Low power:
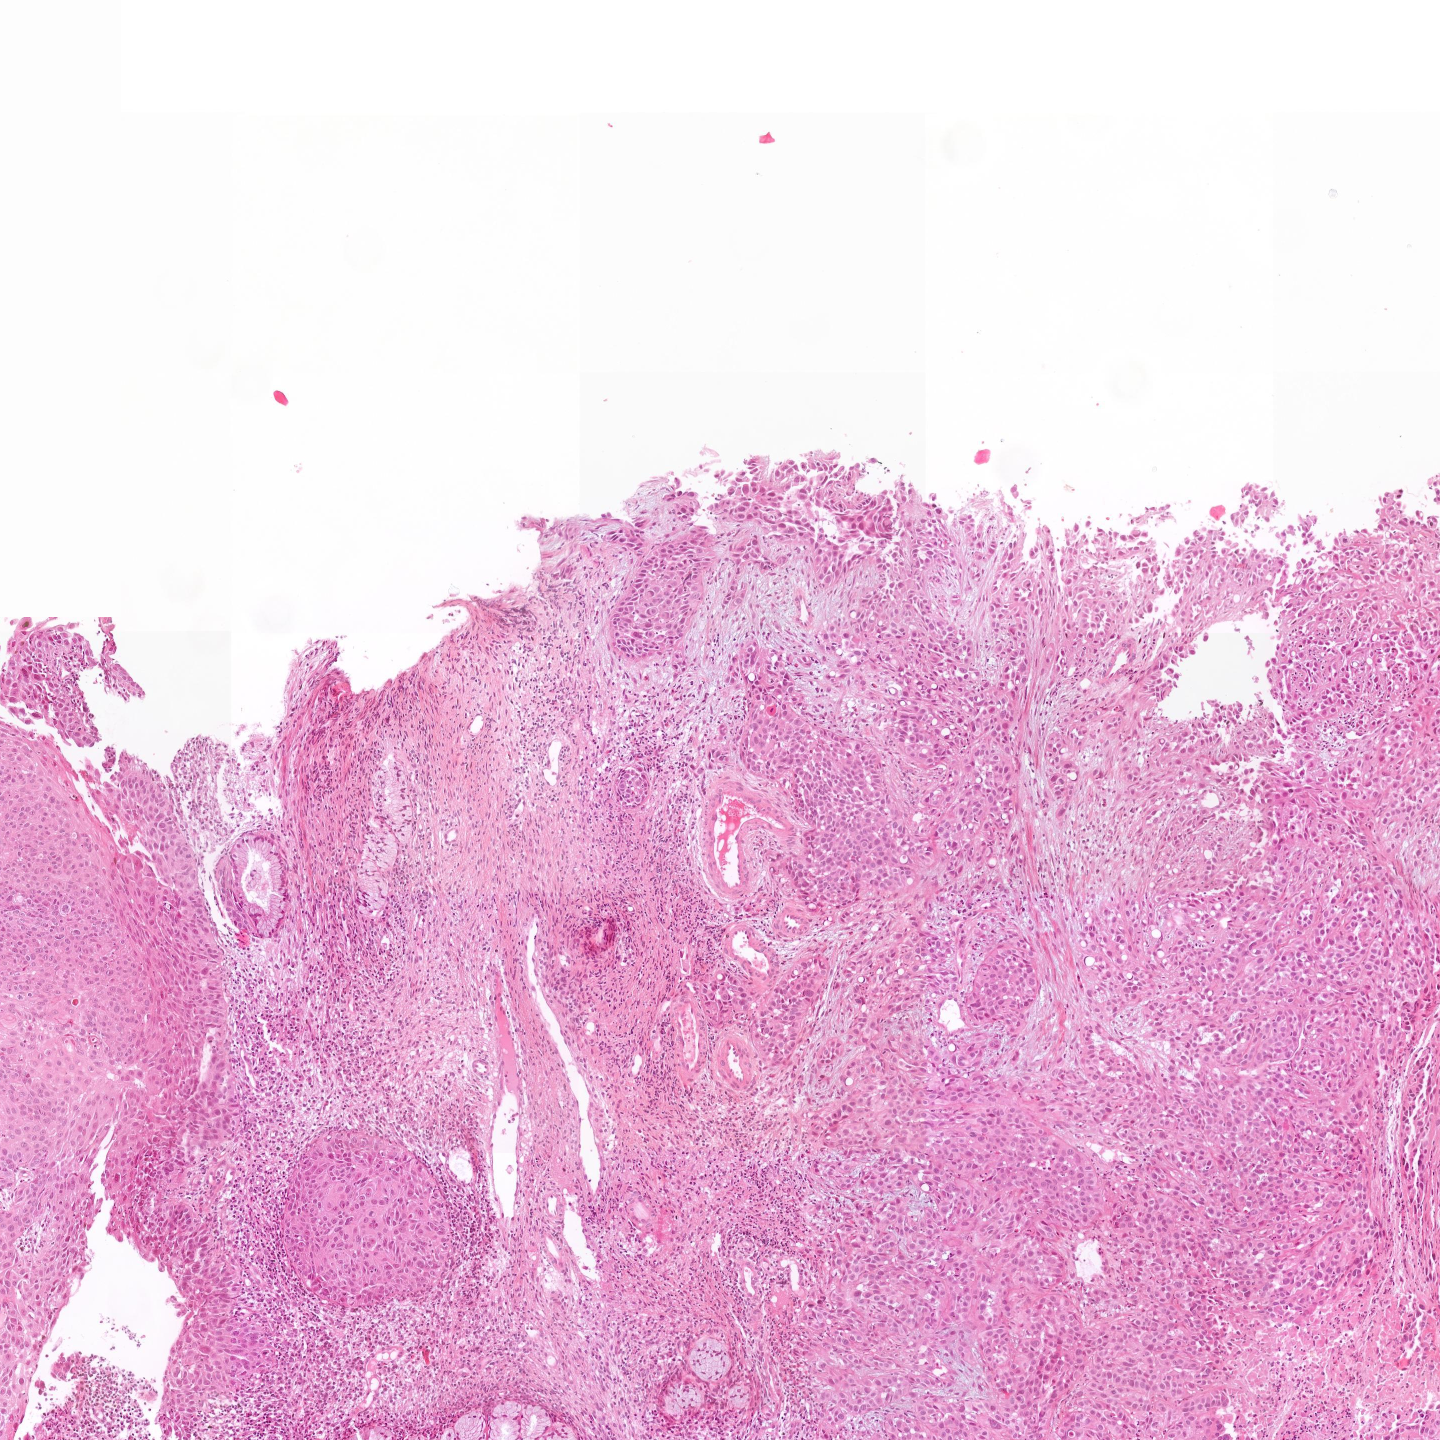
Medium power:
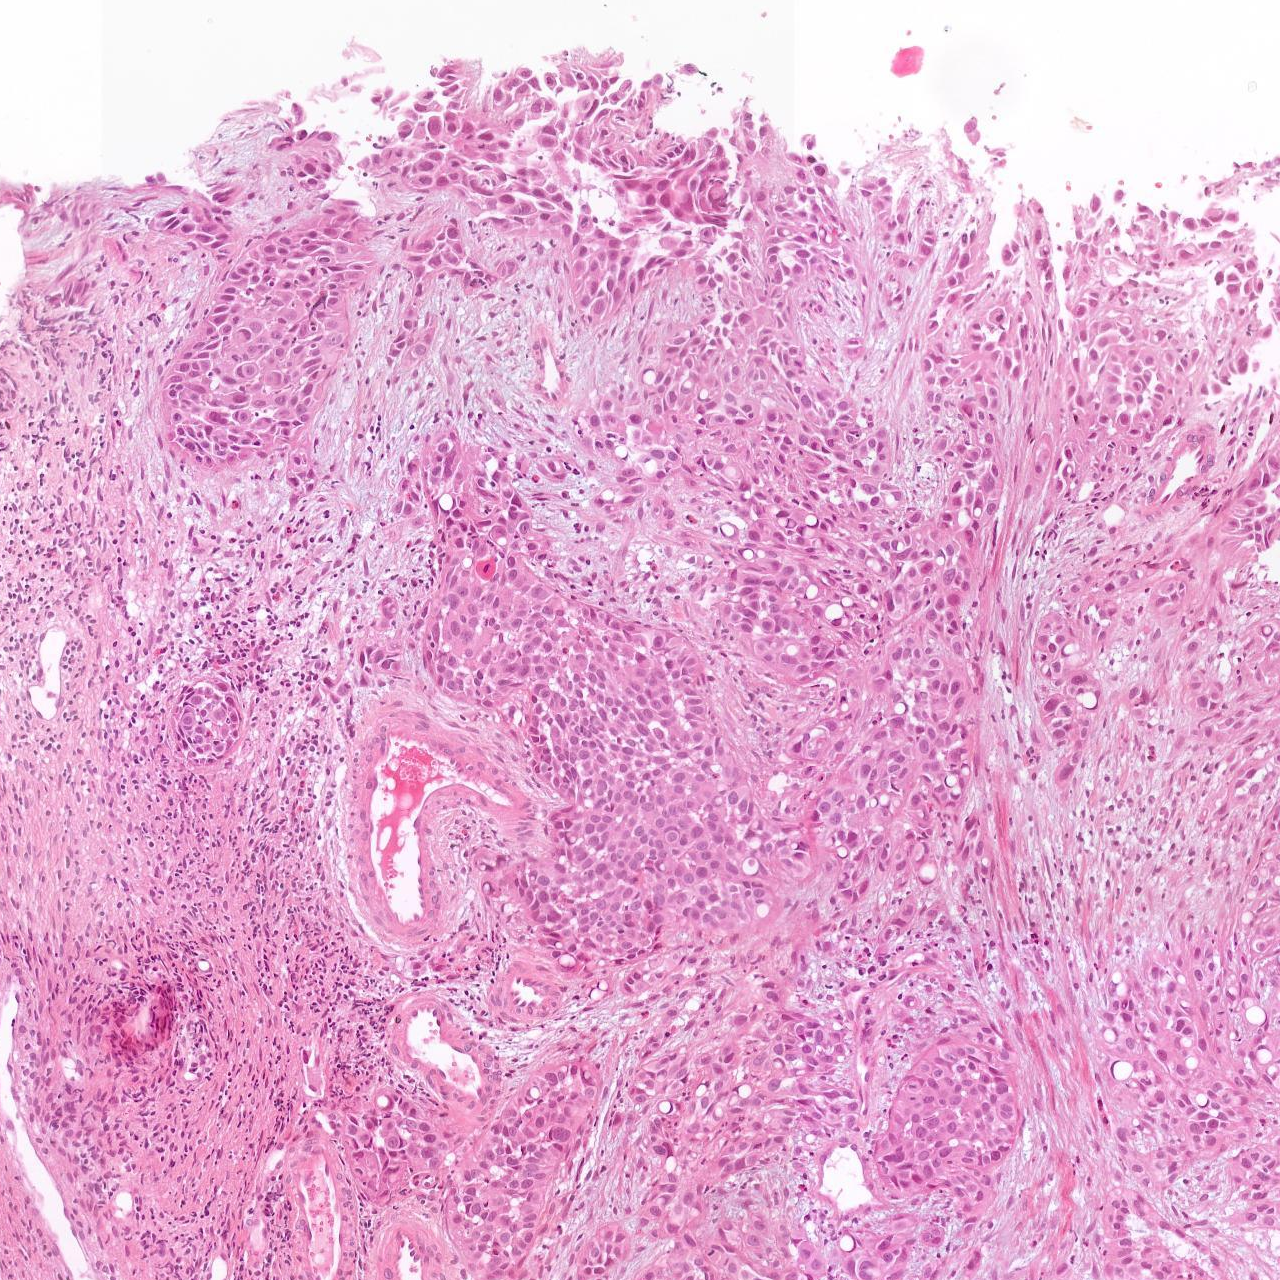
Biopsy of the uterine cervix.
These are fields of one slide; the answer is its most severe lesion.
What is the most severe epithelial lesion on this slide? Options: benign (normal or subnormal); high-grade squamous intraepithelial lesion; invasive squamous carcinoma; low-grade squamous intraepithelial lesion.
Invasive squamous carcinoma.